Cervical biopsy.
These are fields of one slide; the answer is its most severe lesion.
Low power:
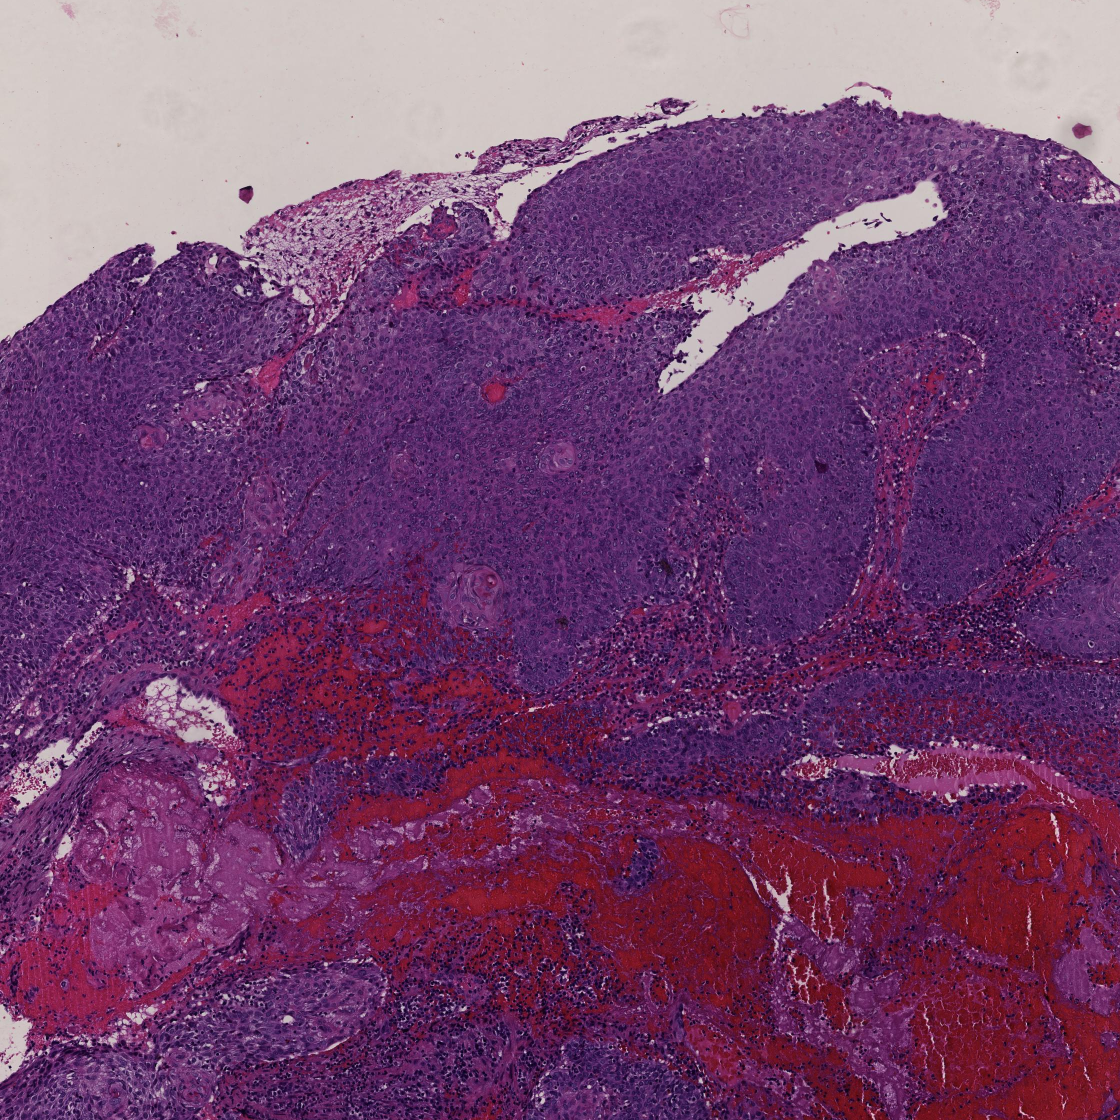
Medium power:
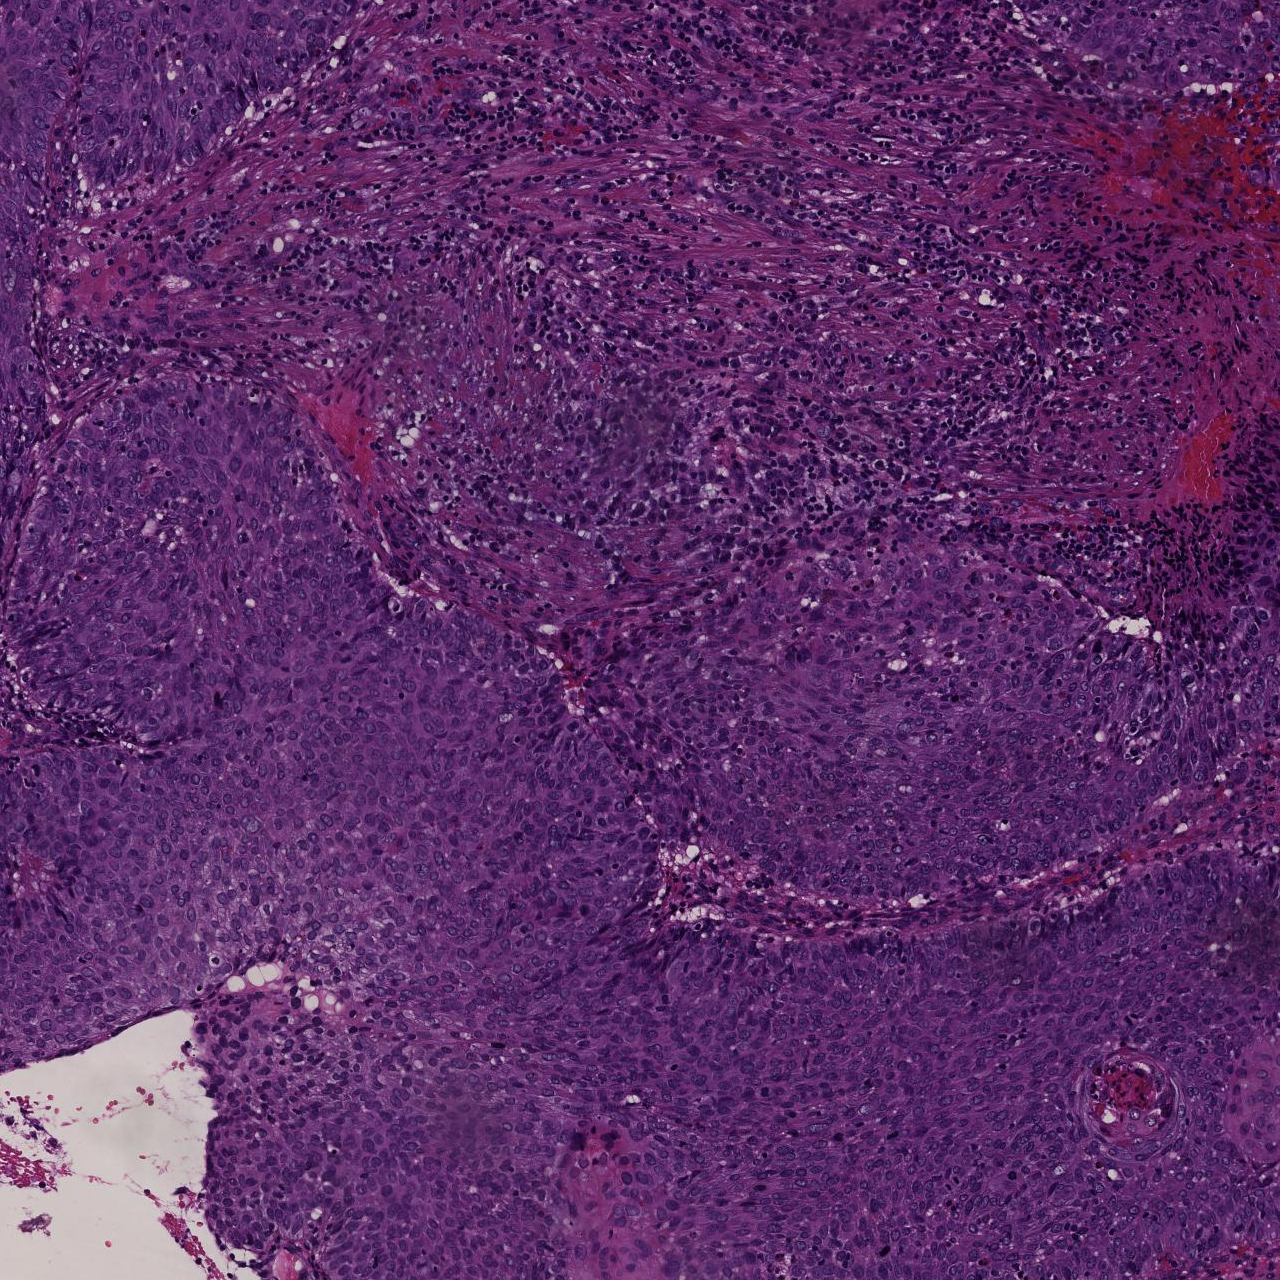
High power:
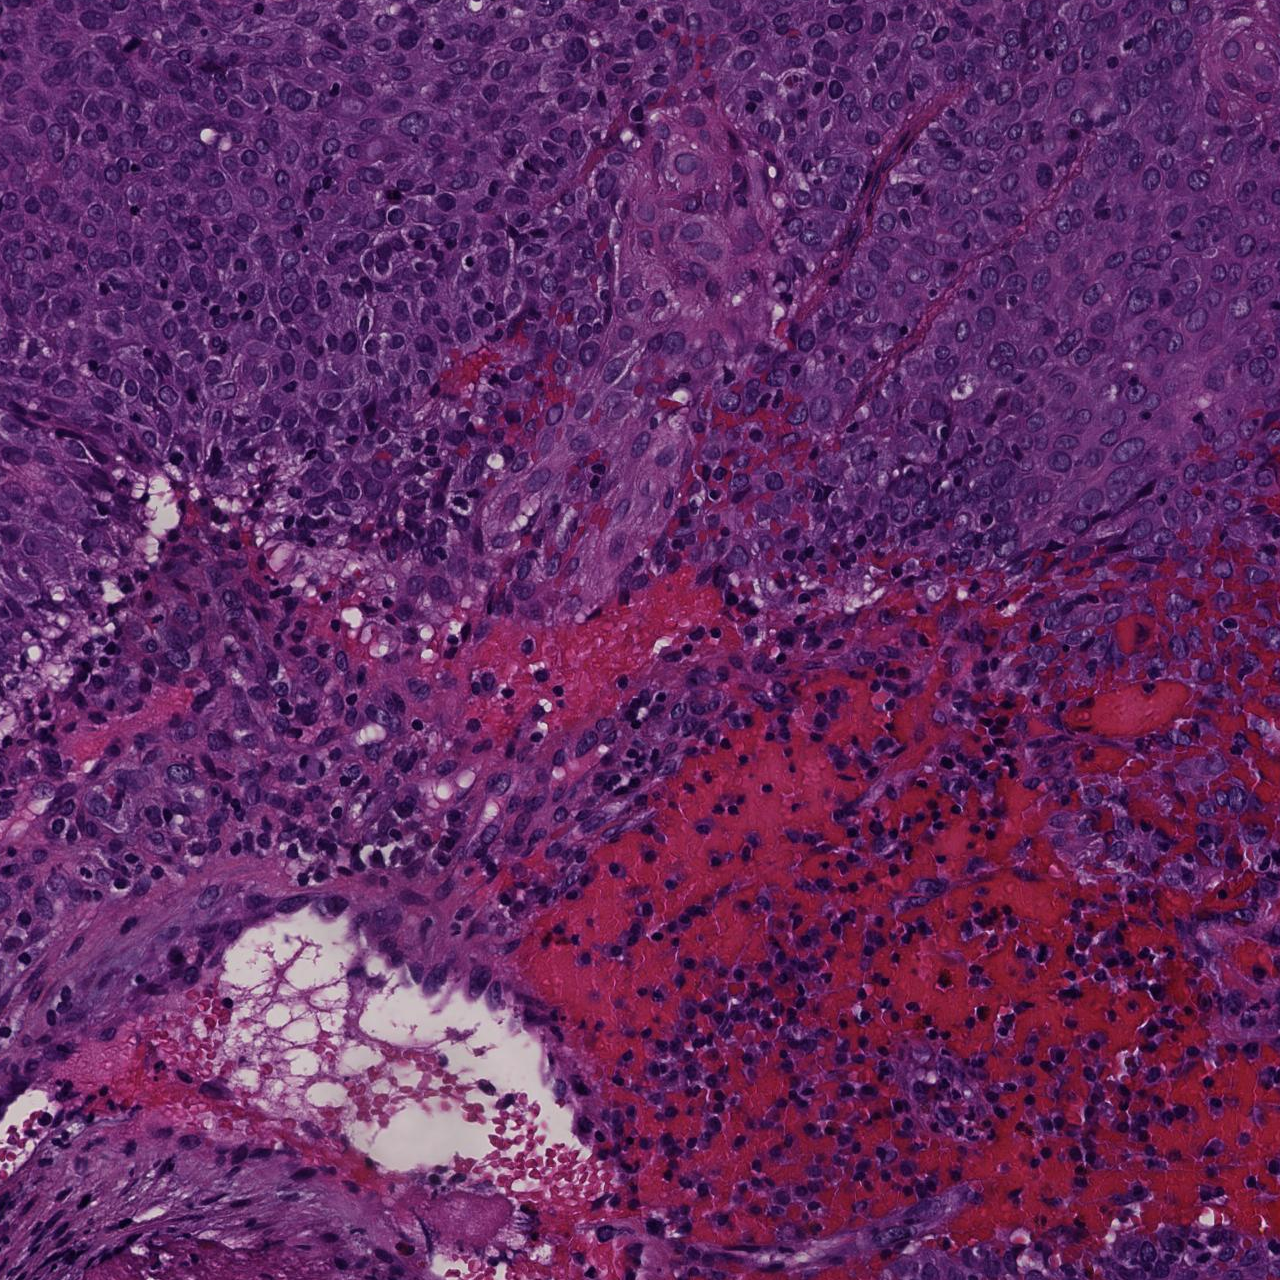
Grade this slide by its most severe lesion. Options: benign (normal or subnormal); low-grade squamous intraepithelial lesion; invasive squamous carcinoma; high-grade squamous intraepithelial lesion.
Invasive squamous carcinoma.